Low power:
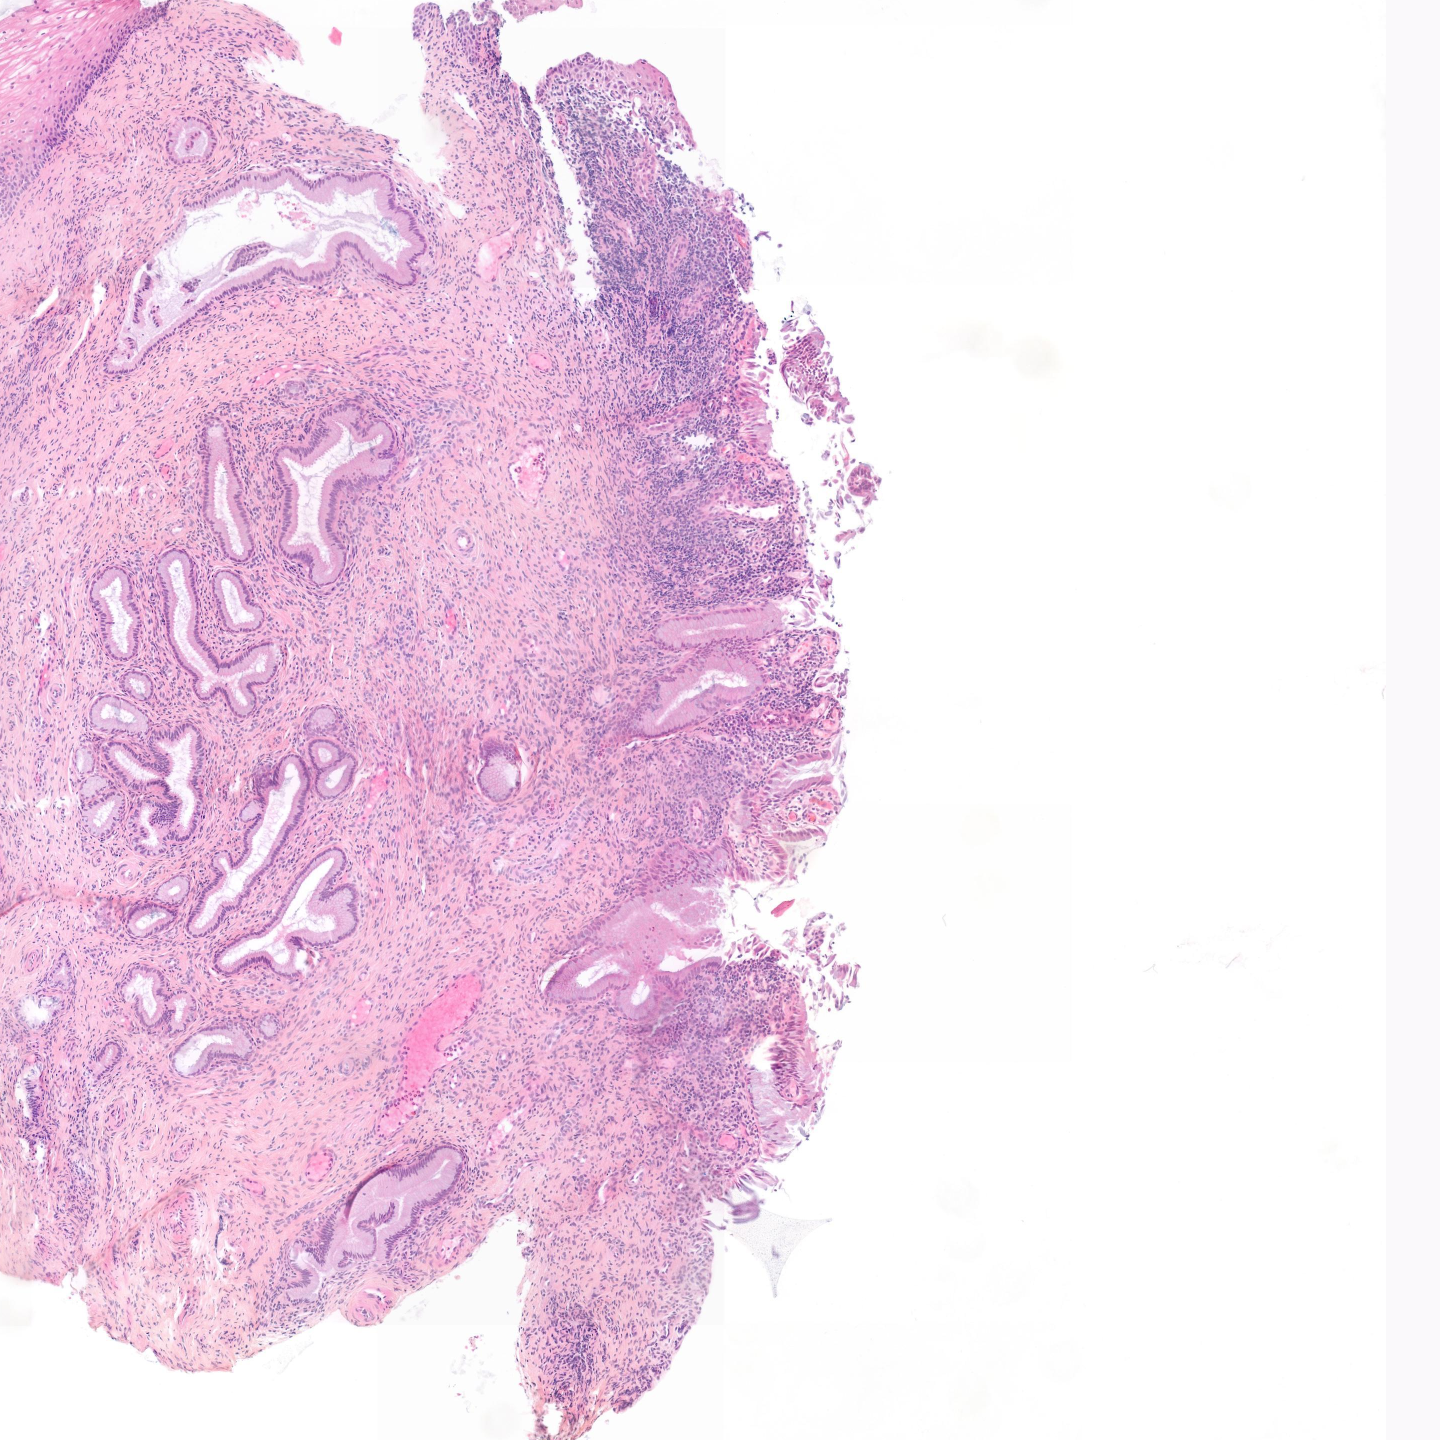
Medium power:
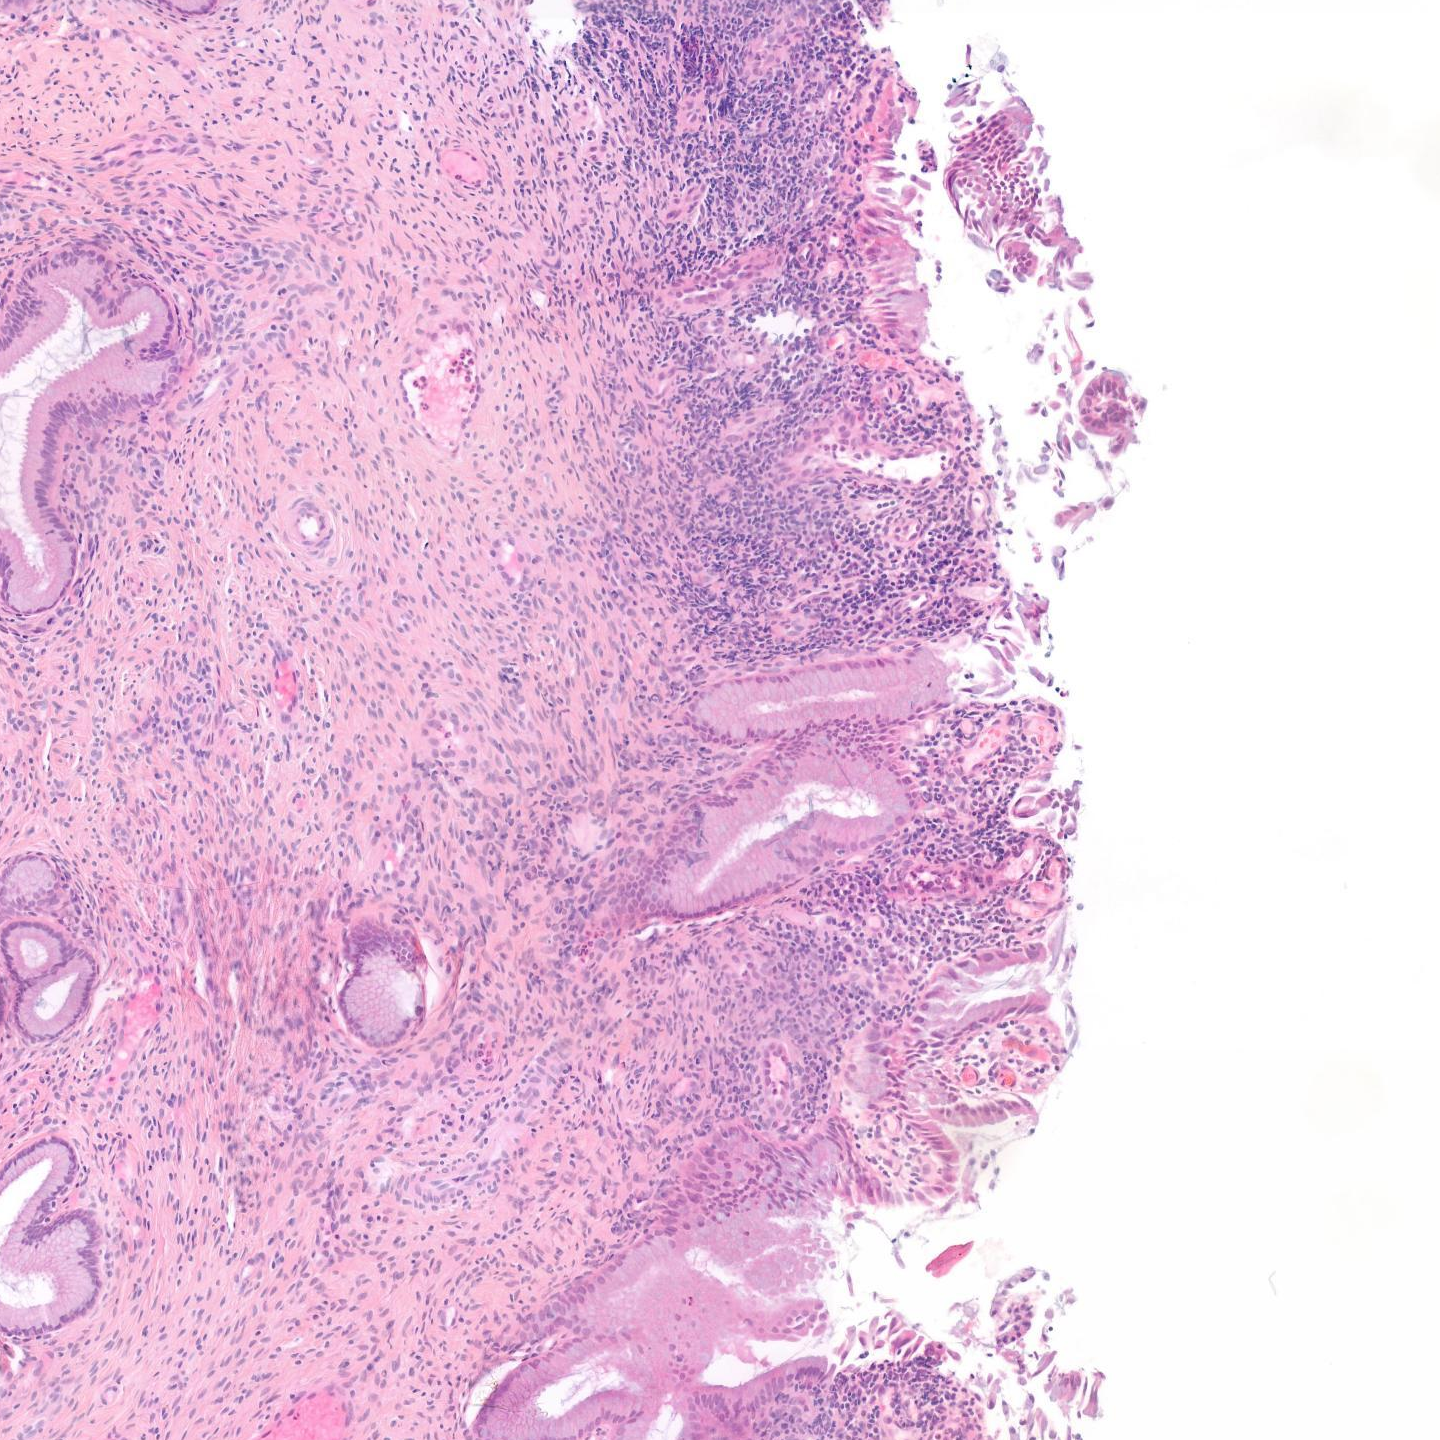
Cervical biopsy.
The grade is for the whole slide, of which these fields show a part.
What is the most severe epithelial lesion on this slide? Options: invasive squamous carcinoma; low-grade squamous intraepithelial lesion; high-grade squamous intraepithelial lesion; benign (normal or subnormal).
Benign (normal or subnormal).